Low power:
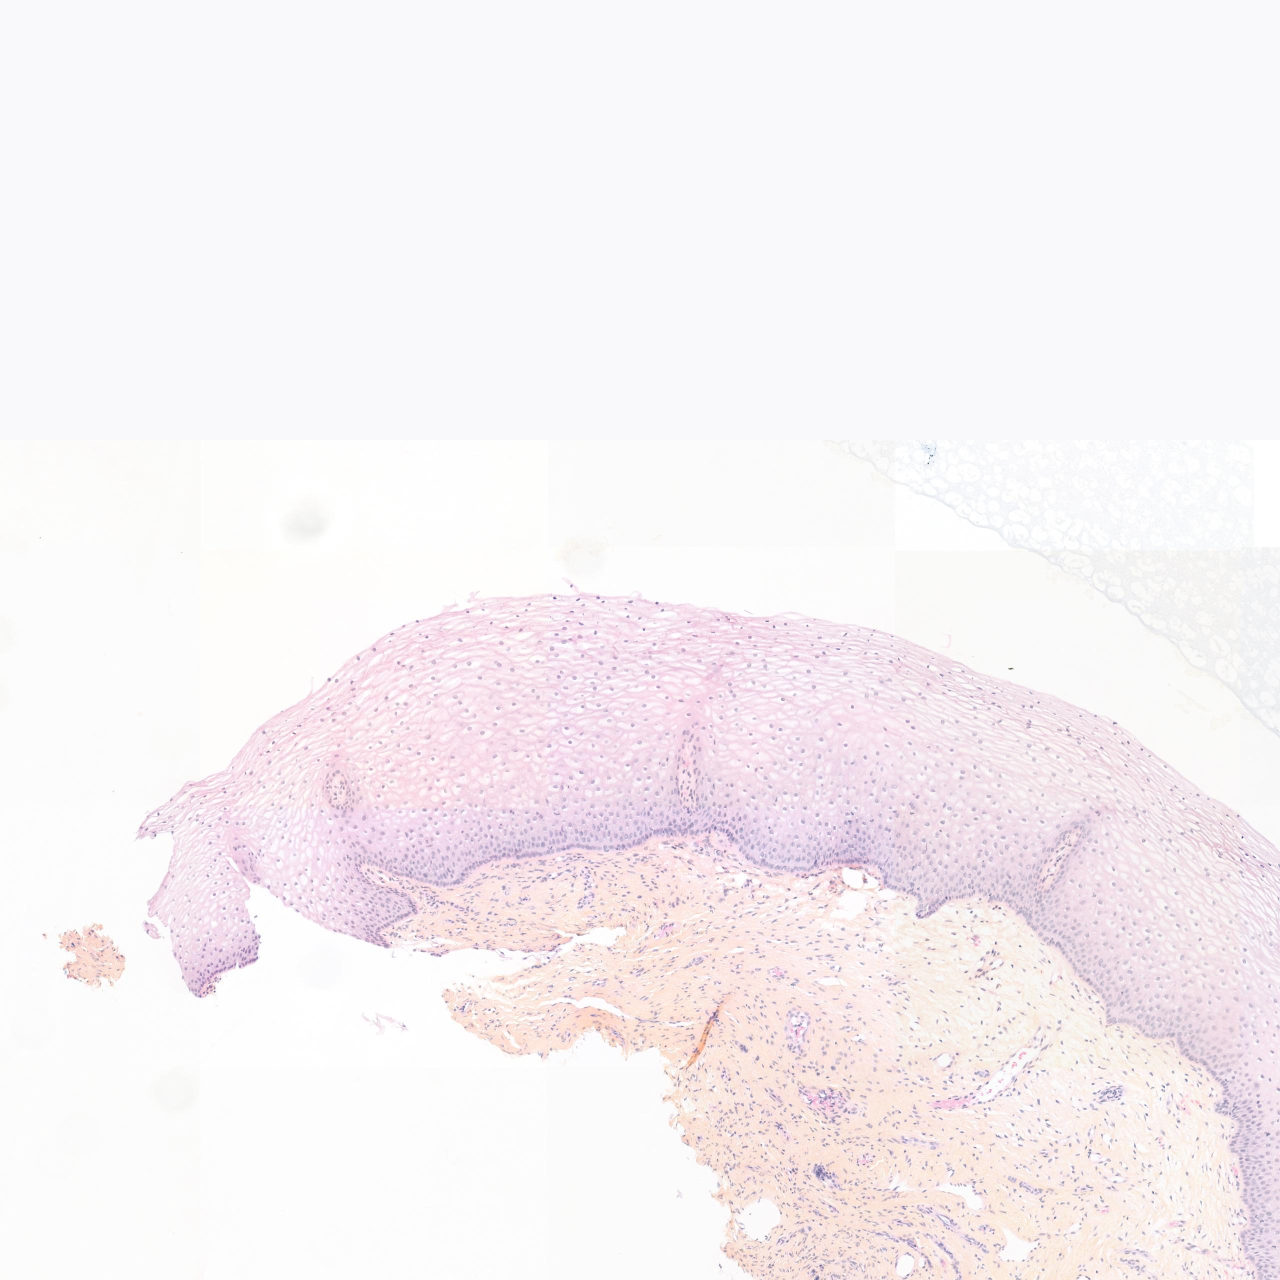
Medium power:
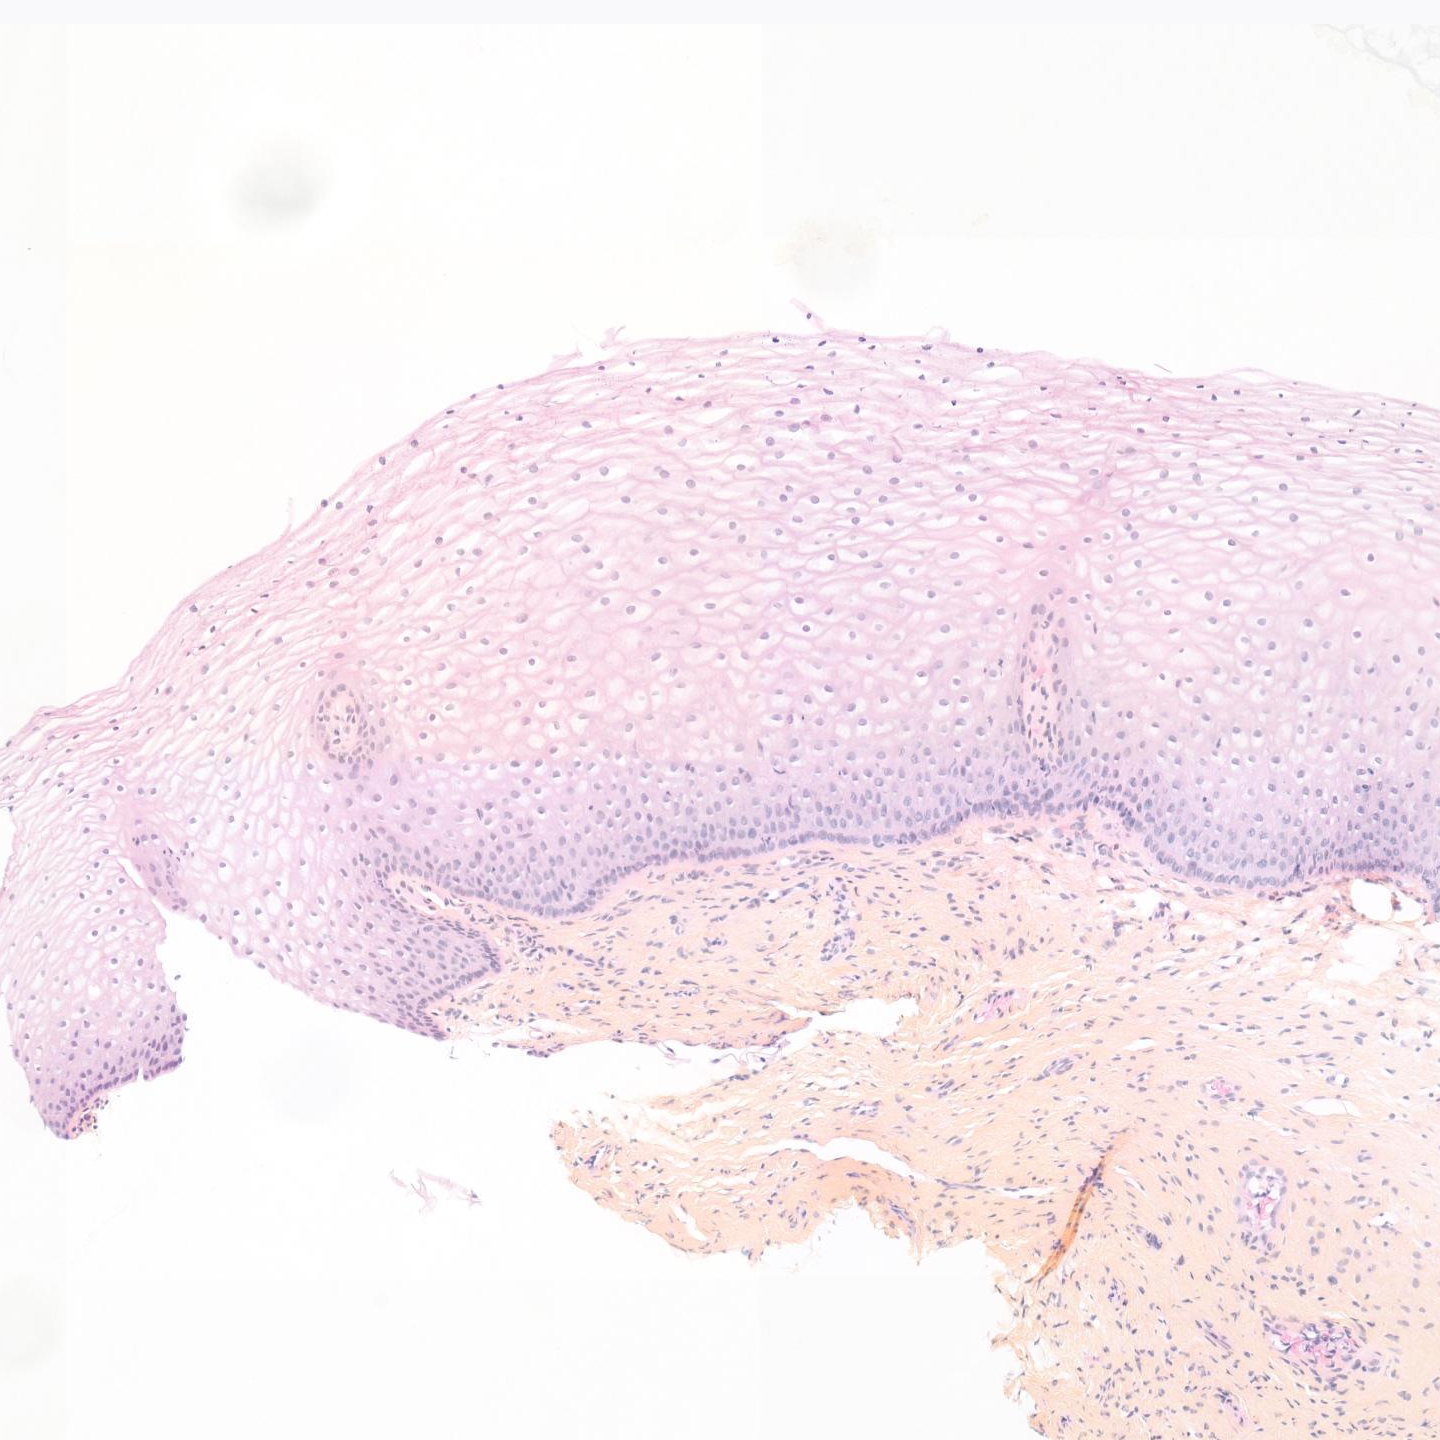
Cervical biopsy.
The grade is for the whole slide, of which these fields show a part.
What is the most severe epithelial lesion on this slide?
Slide grade: benign.